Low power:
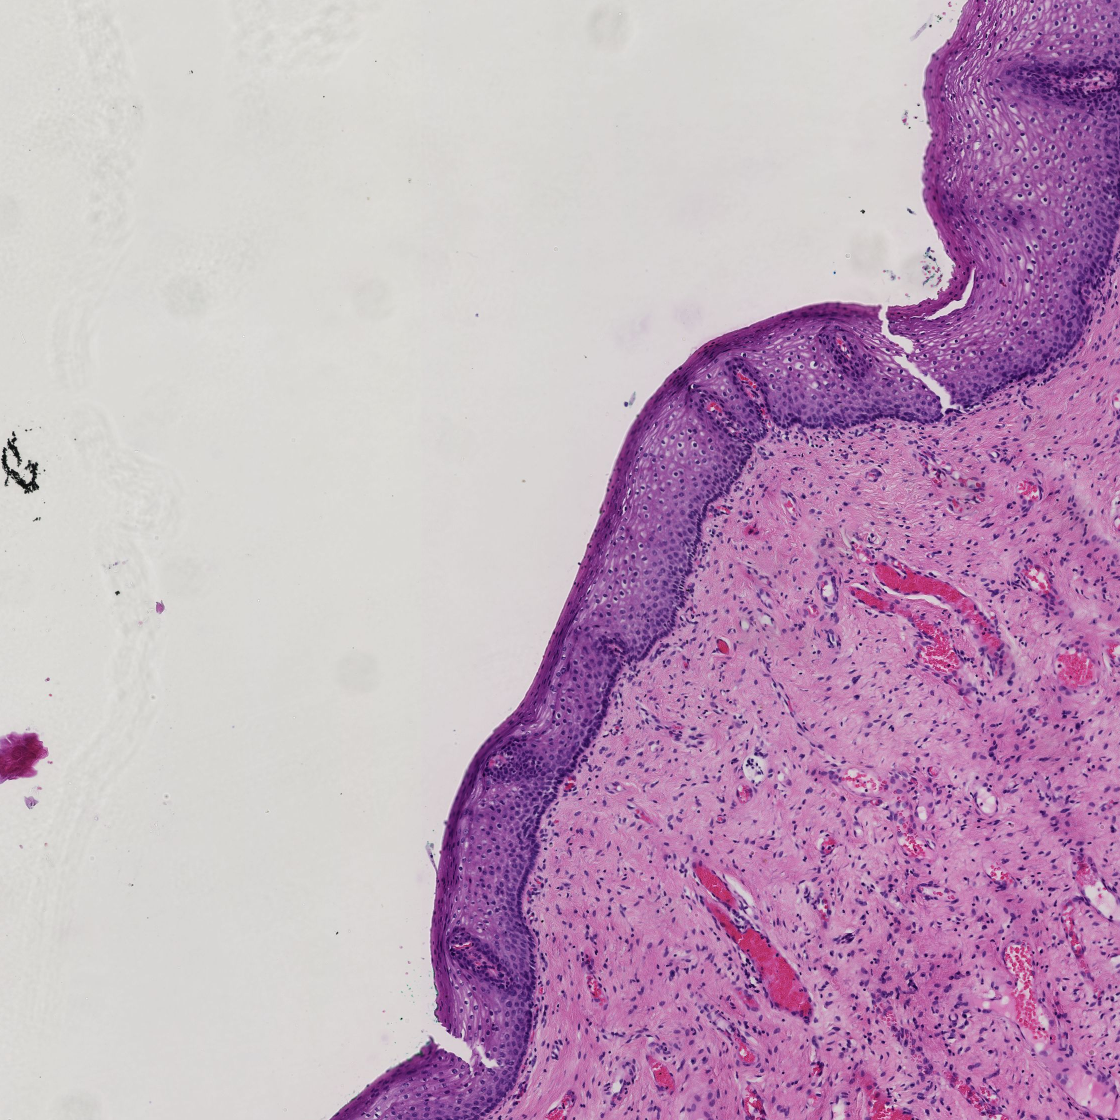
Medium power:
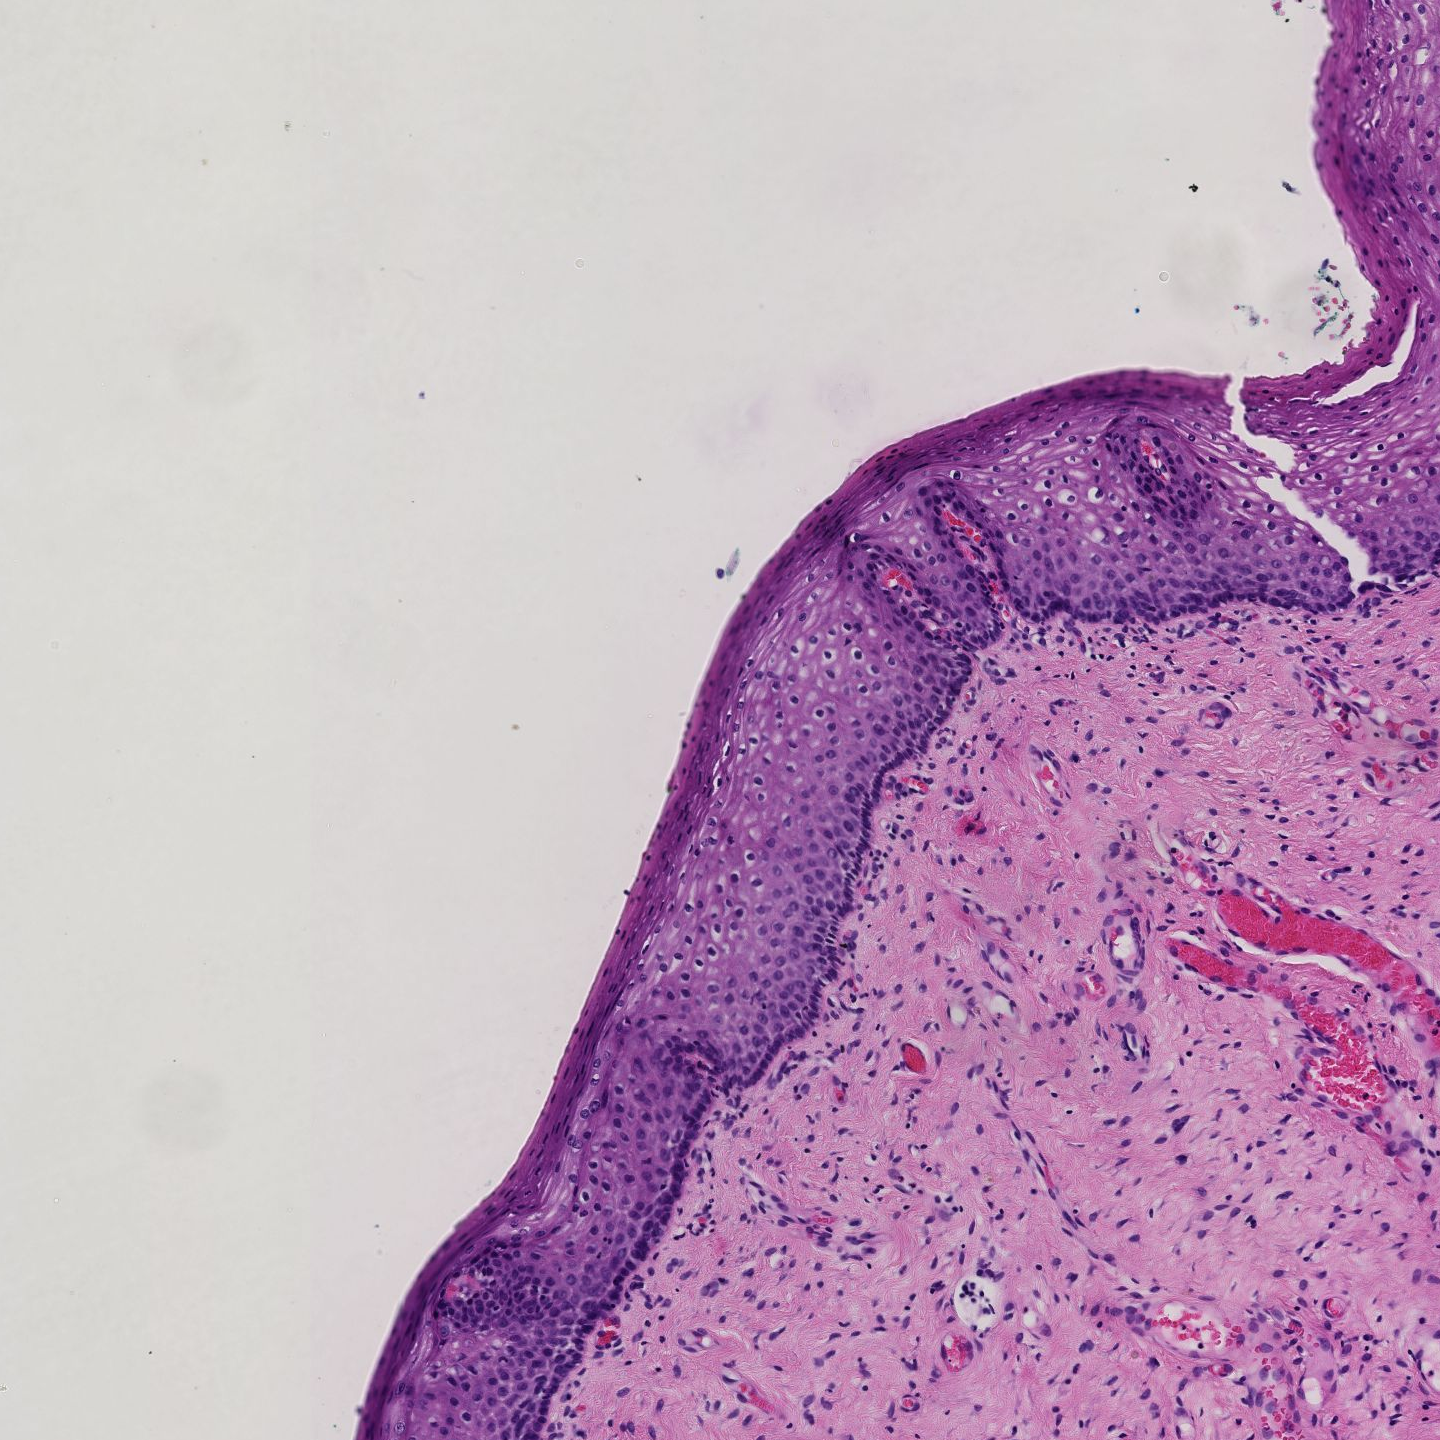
Cervical conization.
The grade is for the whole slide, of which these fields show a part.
Benign.